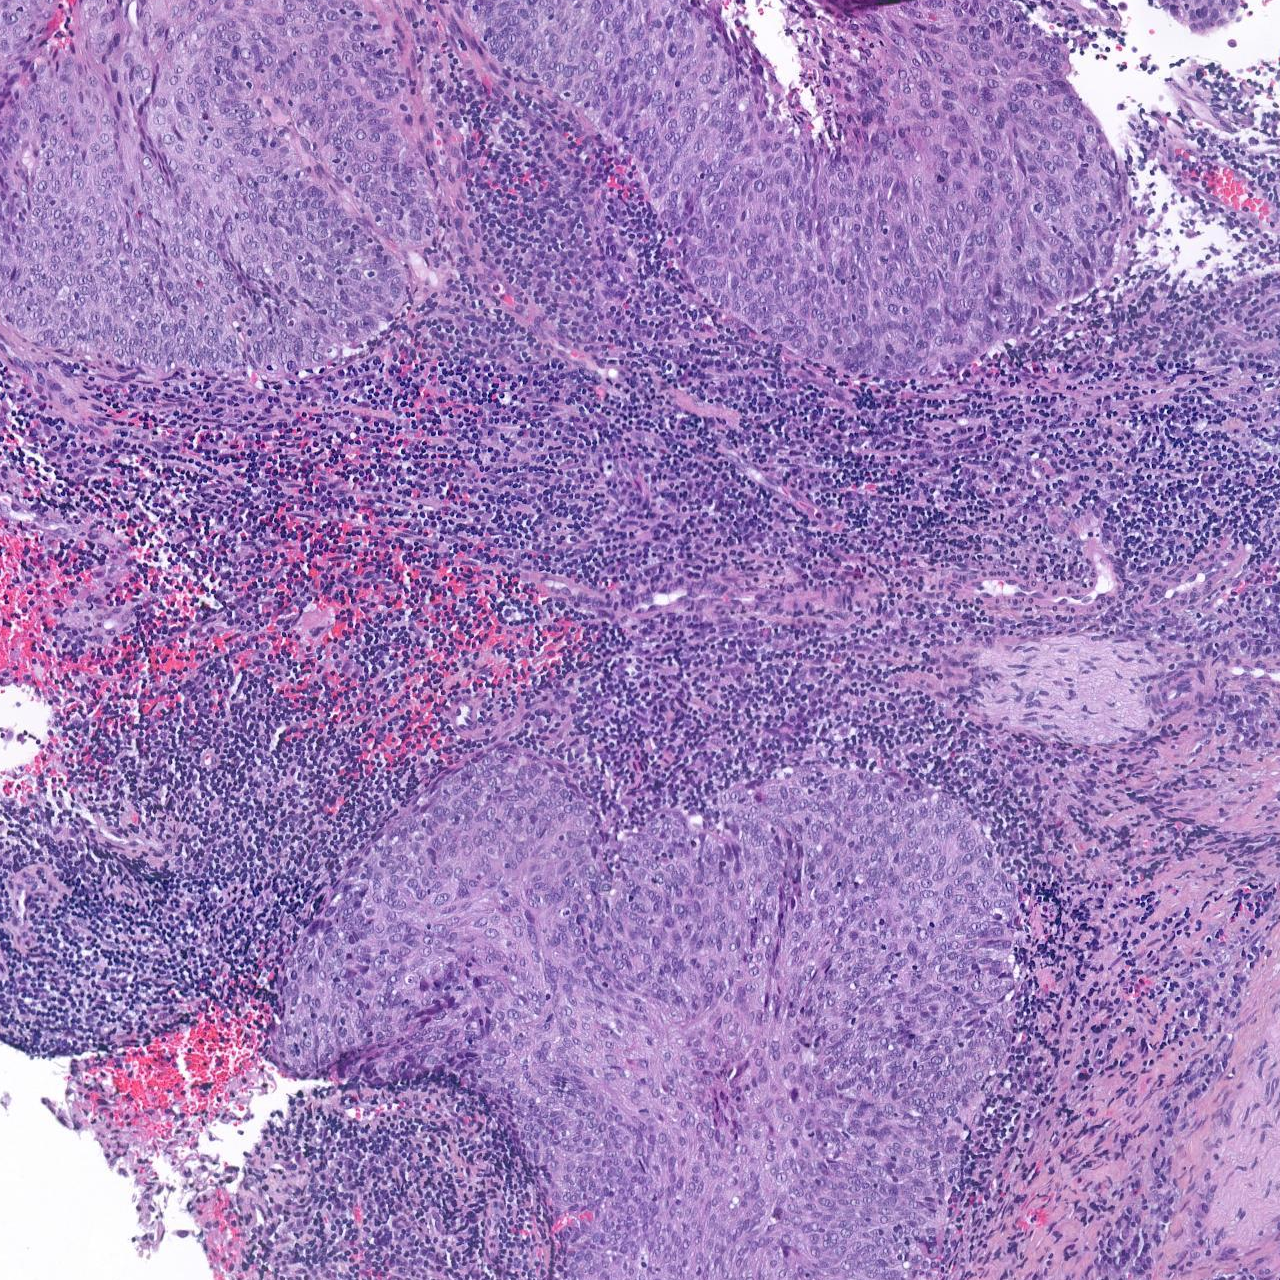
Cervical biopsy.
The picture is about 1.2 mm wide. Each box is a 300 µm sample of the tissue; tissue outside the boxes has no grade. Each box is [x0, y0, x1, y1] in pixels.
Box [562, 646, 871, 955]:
Invasive cancer (squamous carcinoma).